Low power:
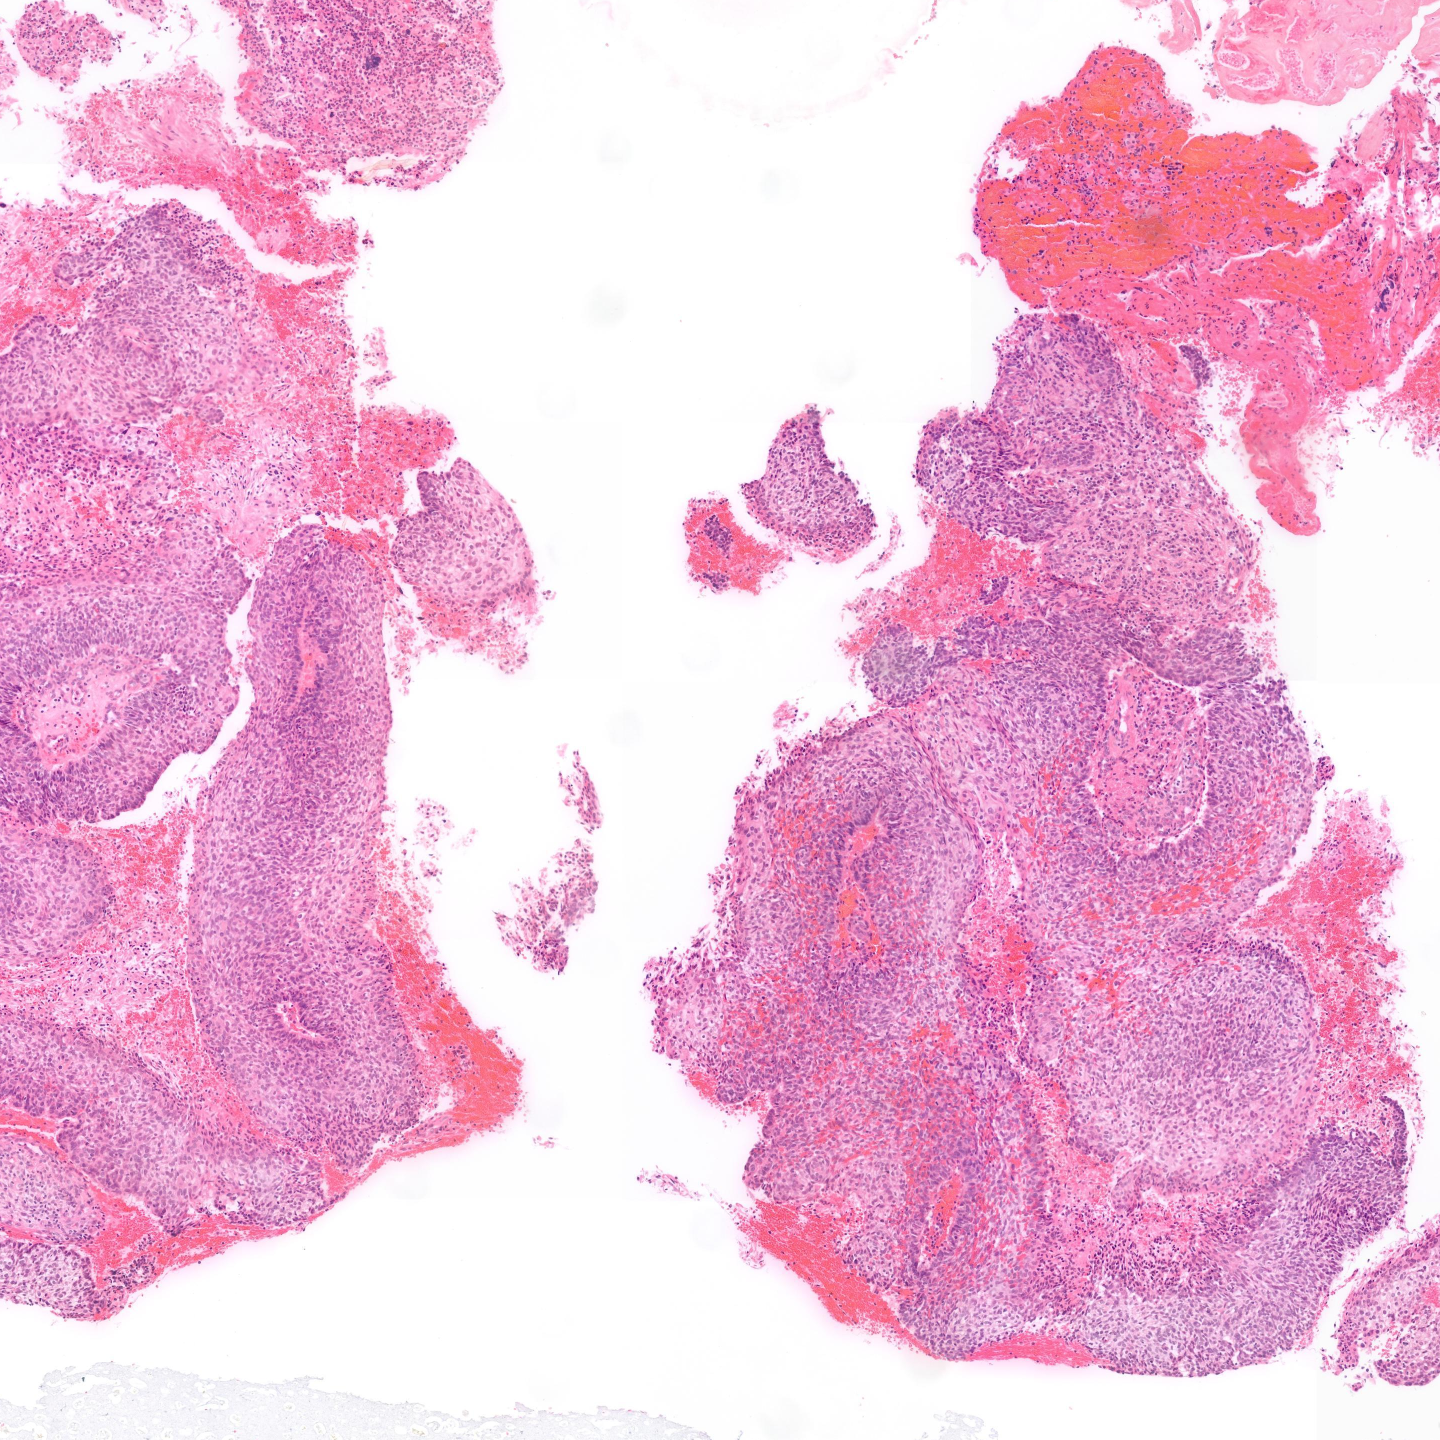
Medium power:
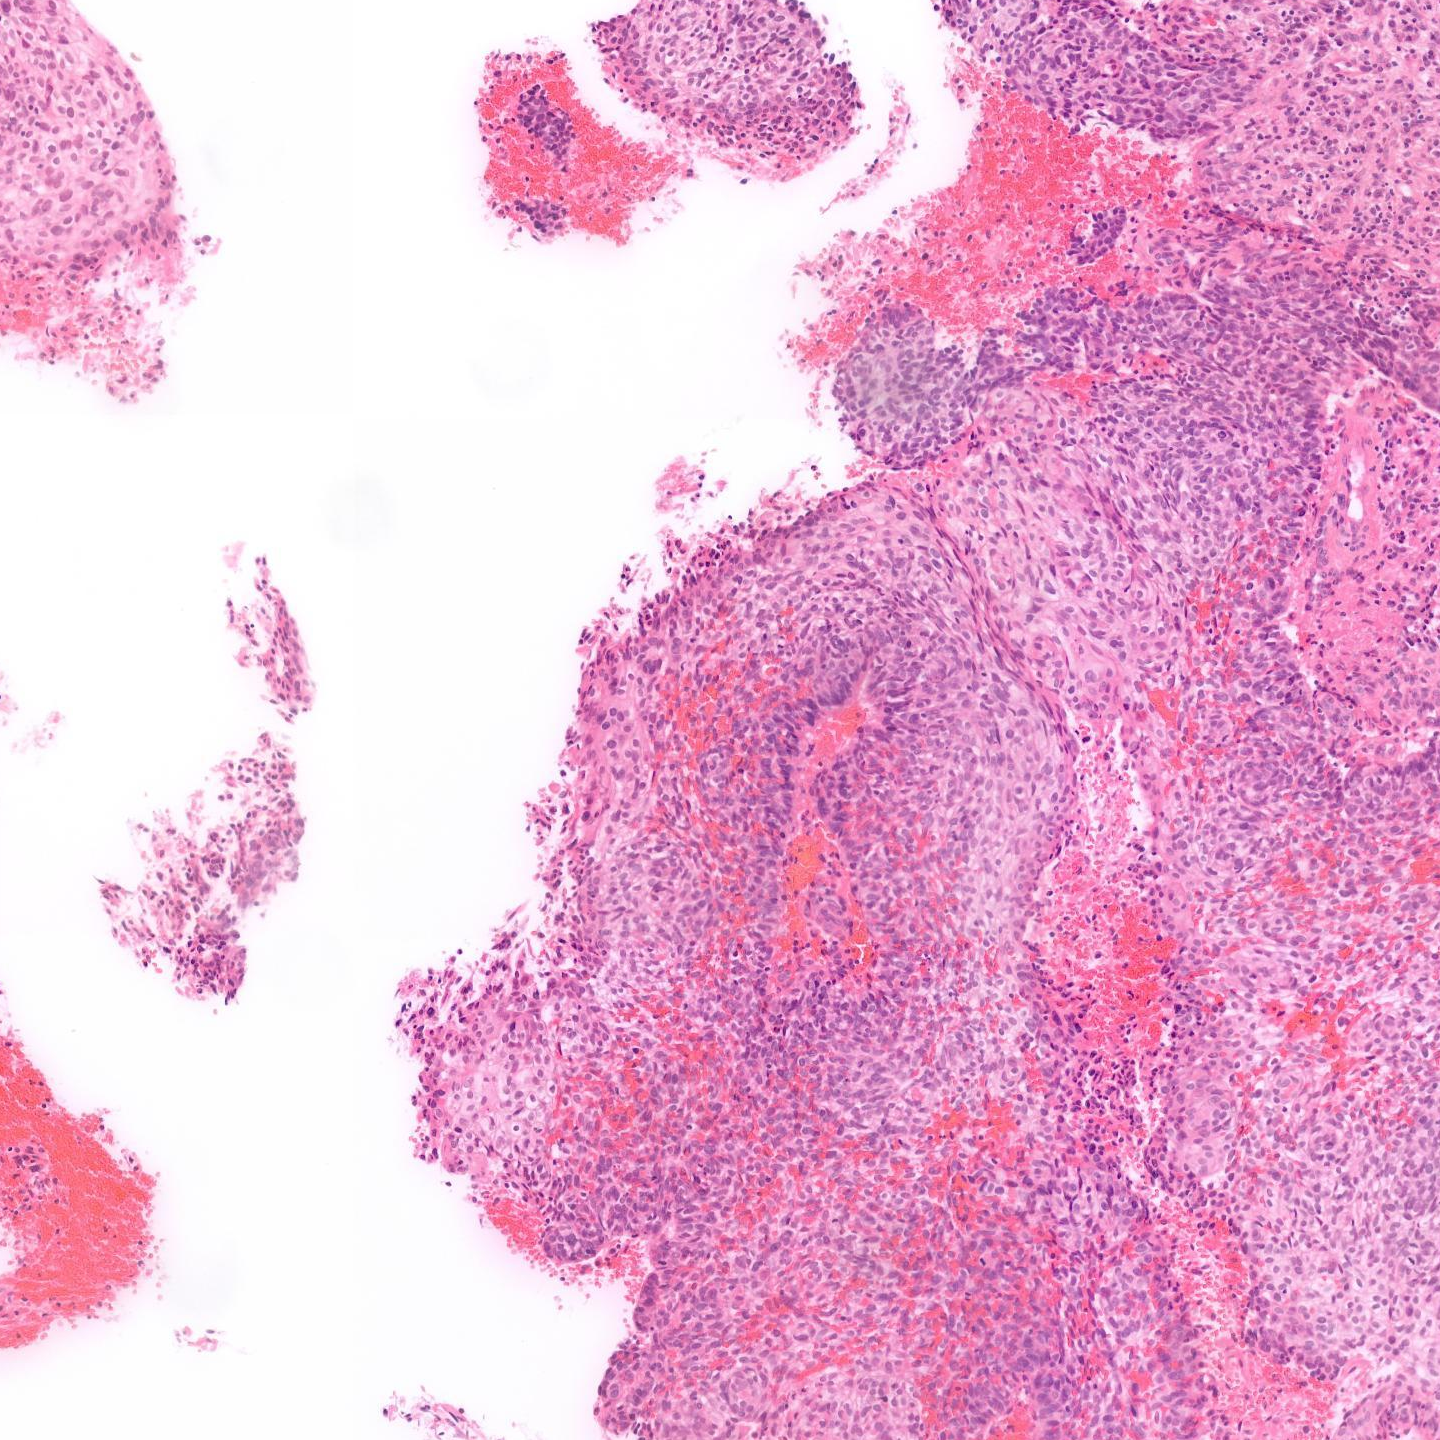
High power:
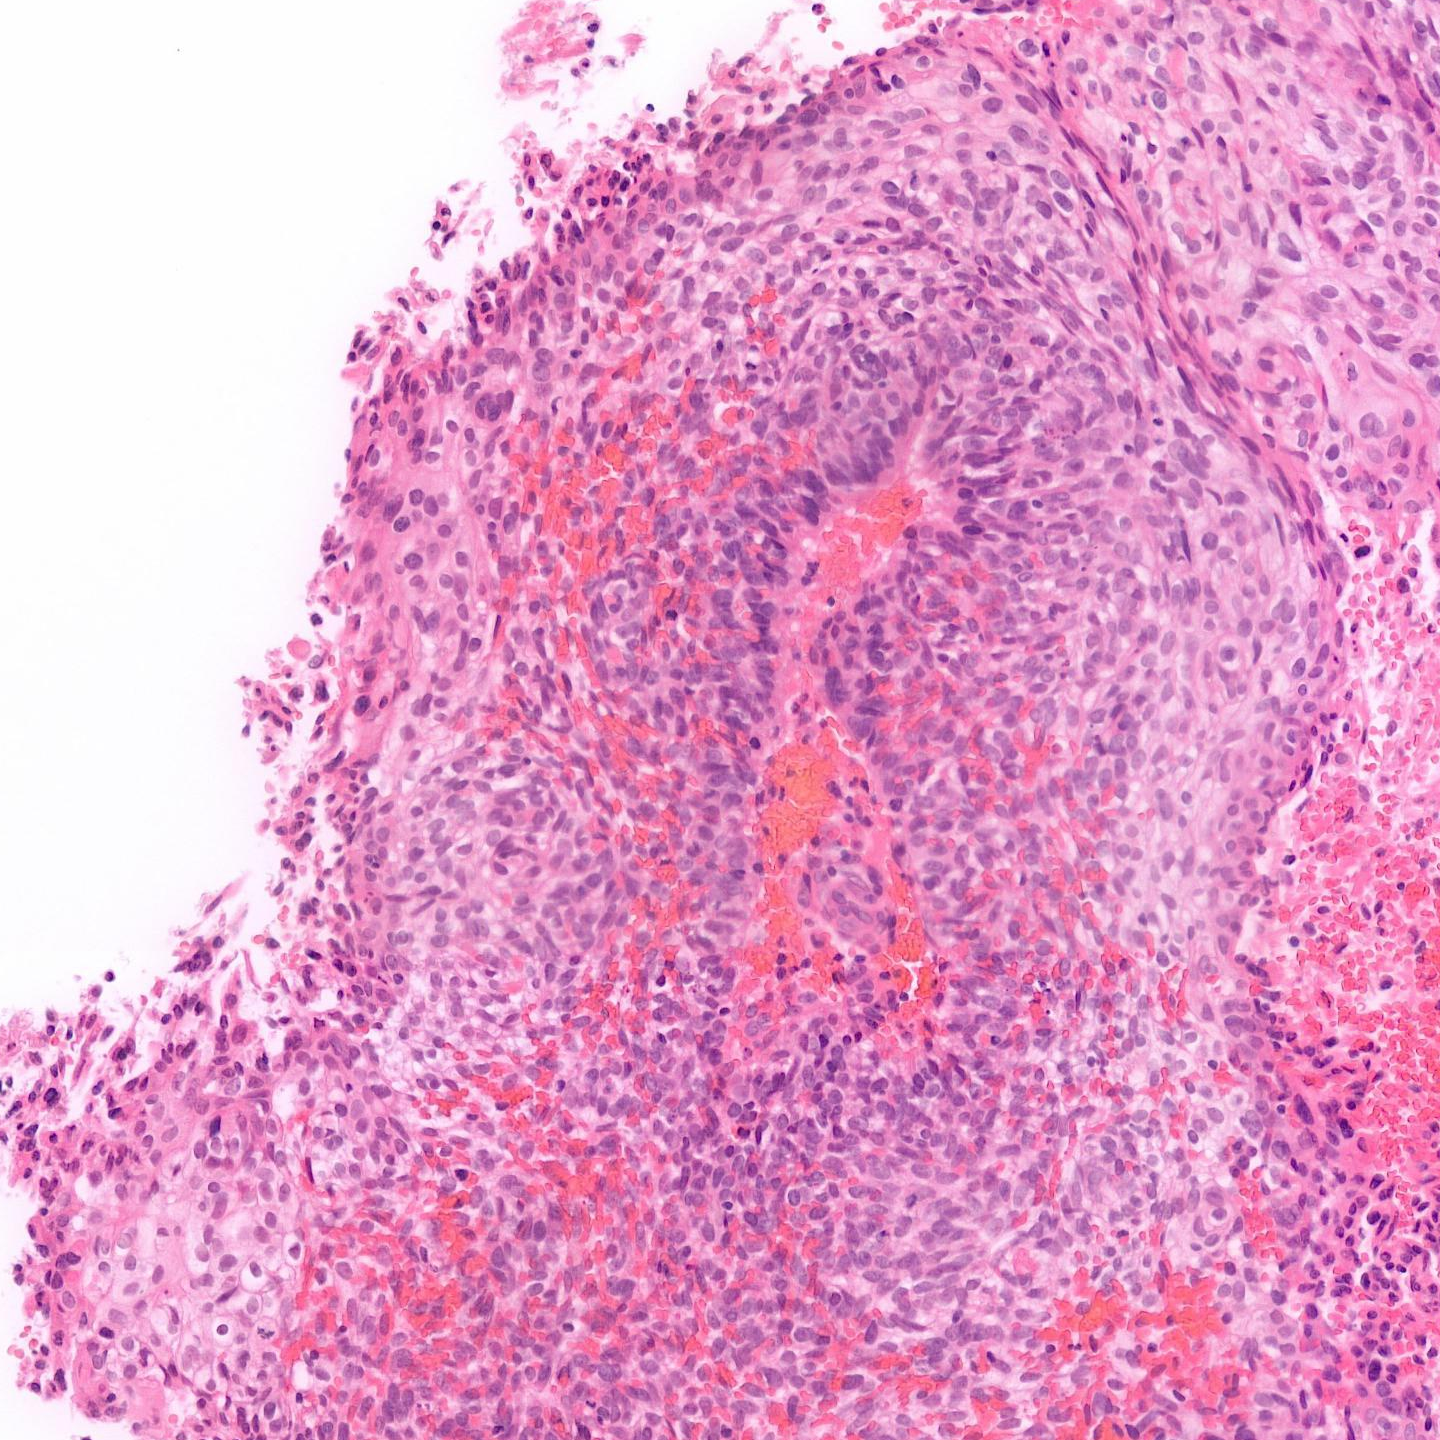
Cervical biopsy.
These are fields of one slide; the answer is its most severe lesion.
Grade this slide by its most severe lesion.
Slide grade: invasive squamous carcinoma.